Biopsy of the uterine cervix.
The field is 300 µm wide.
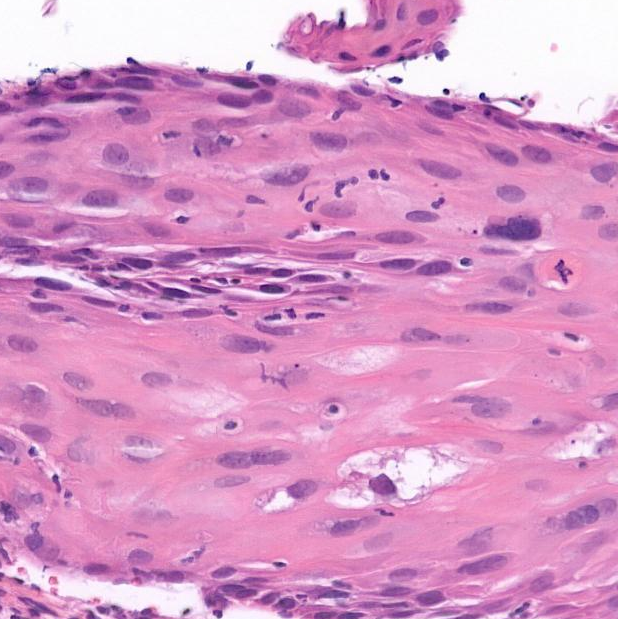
Low-grade squamous intraepithelial lesion.